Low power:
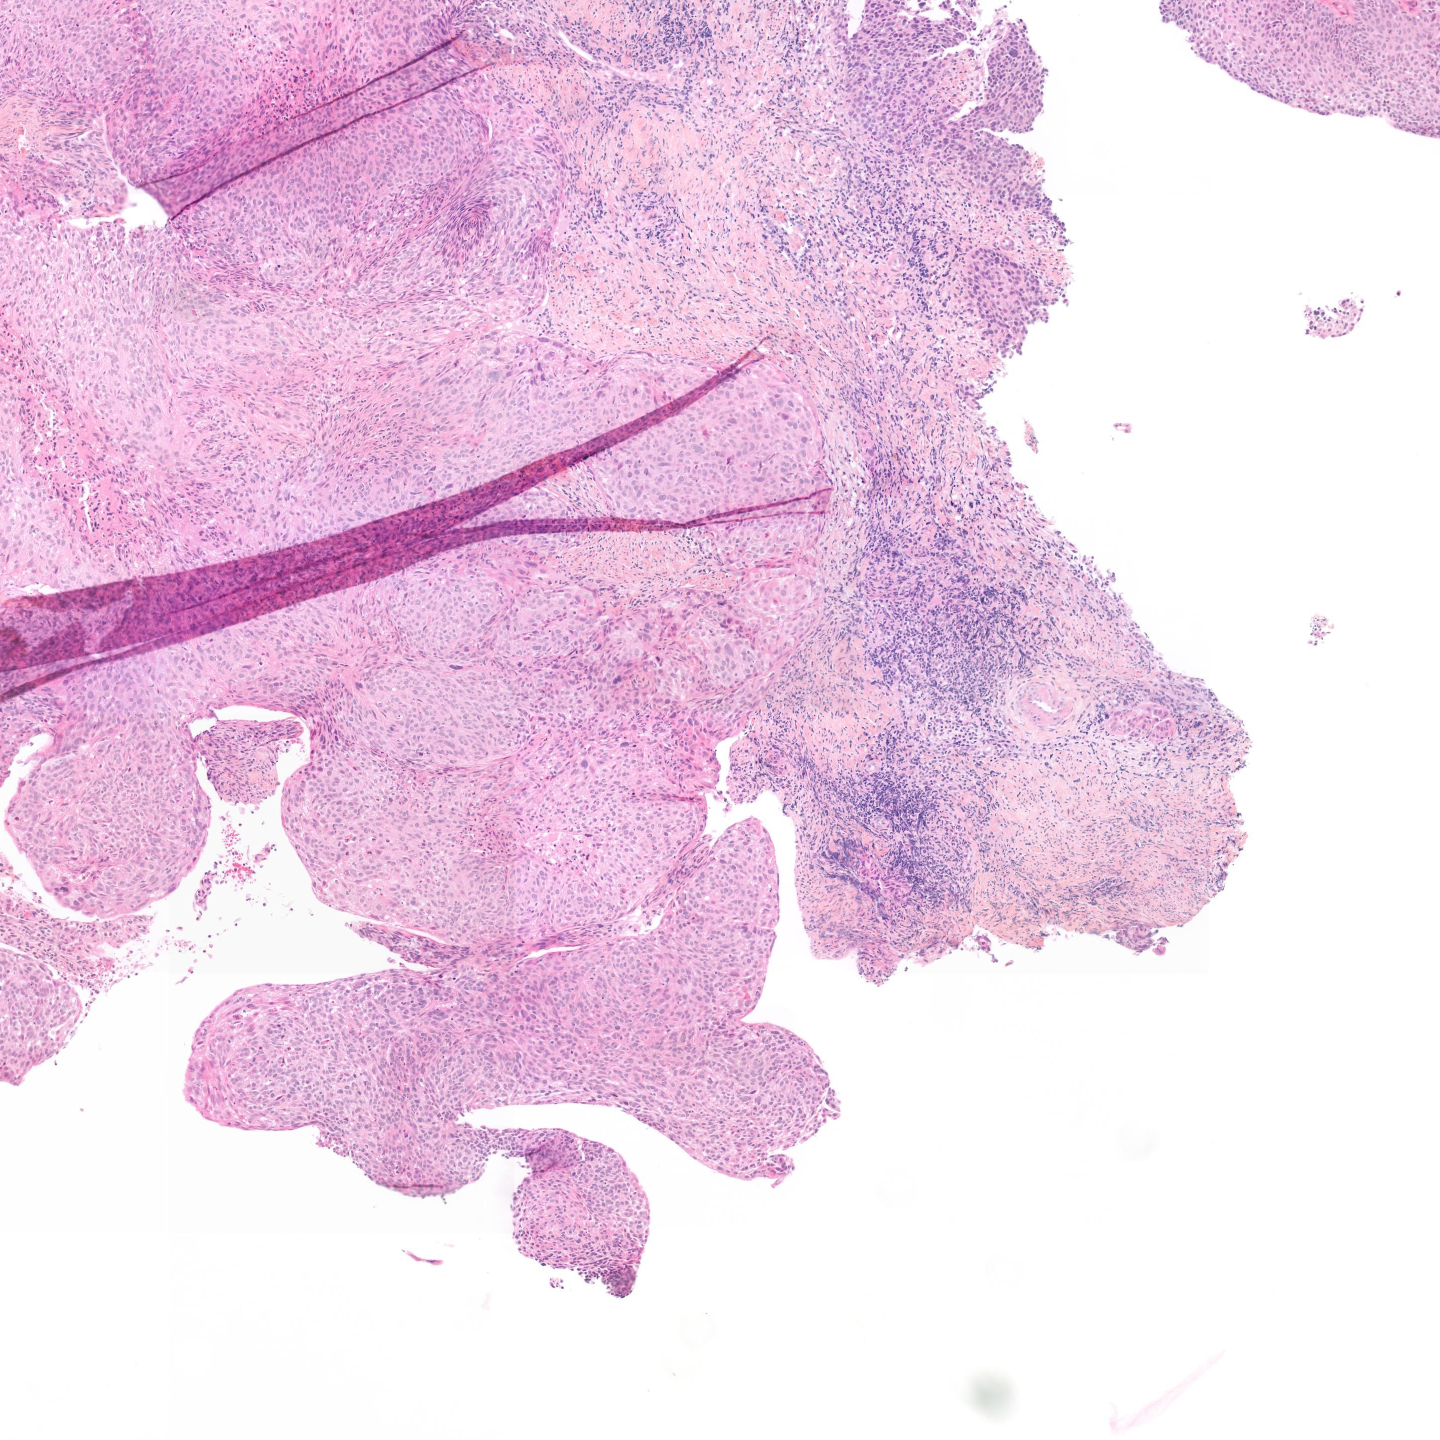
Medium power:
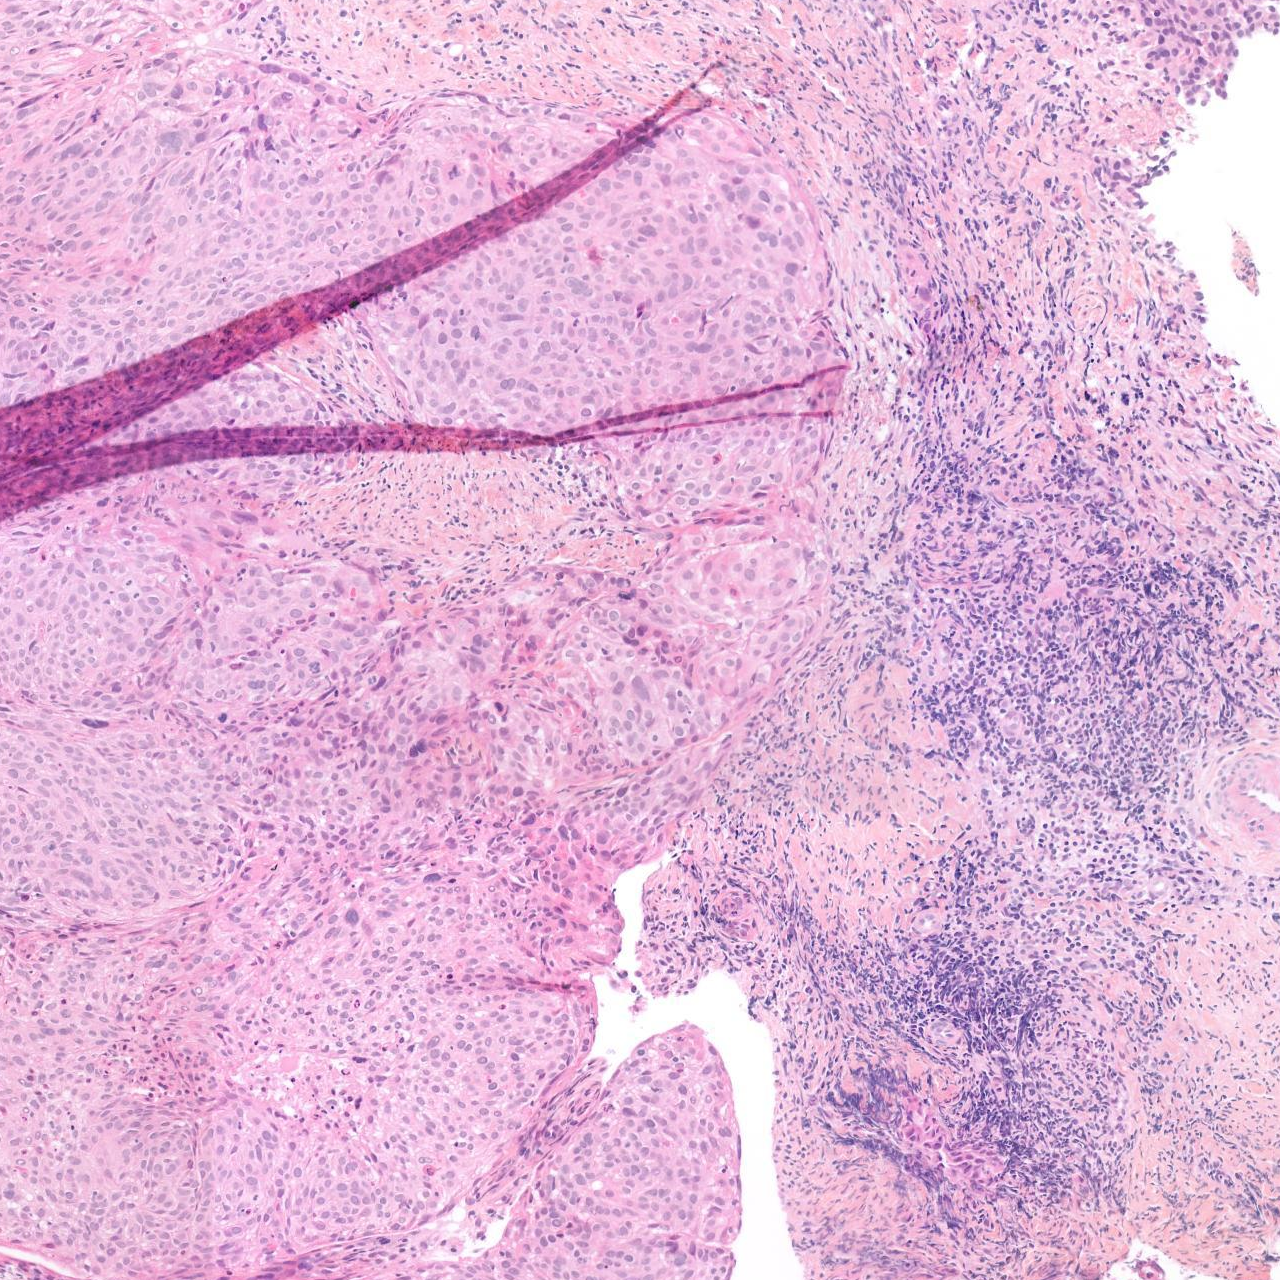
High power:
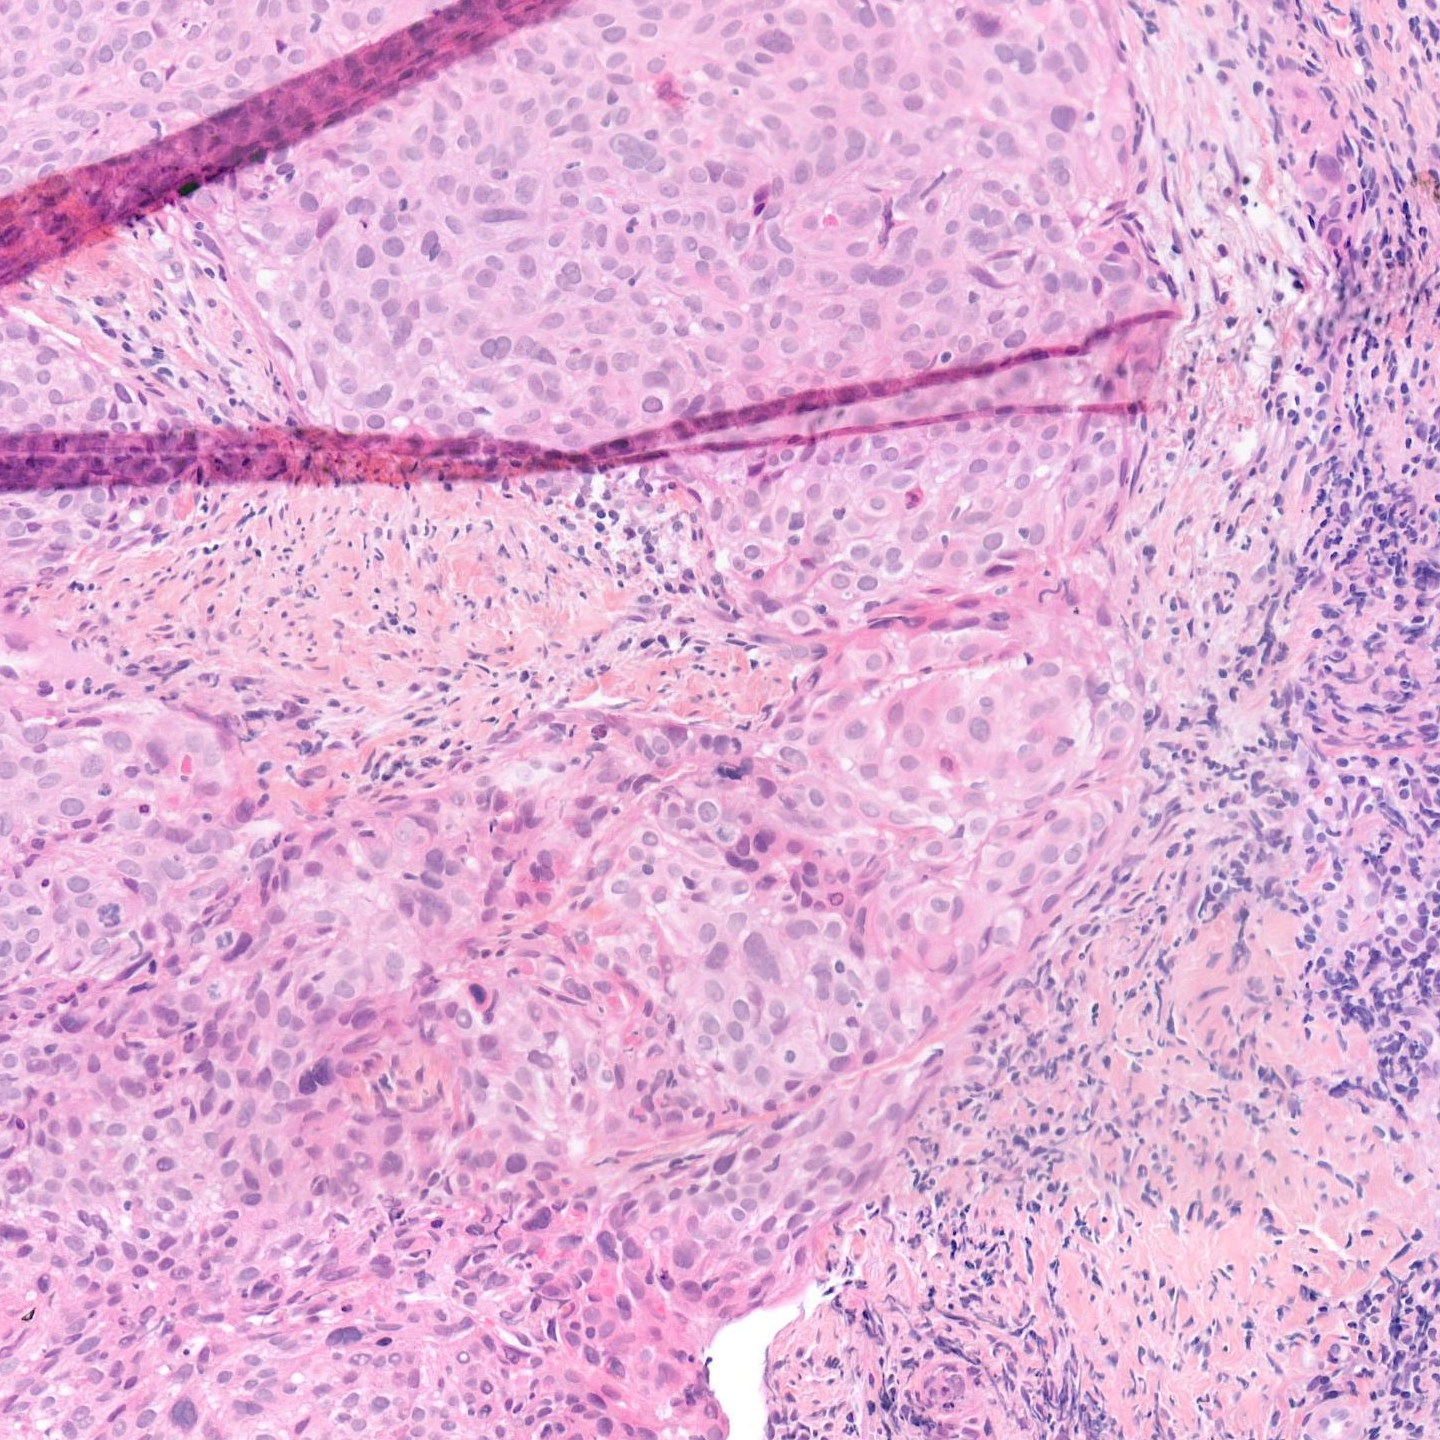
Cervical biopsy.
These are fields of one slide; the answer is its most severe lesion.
Slide grade: invasive cancer (squamous carcinoma).